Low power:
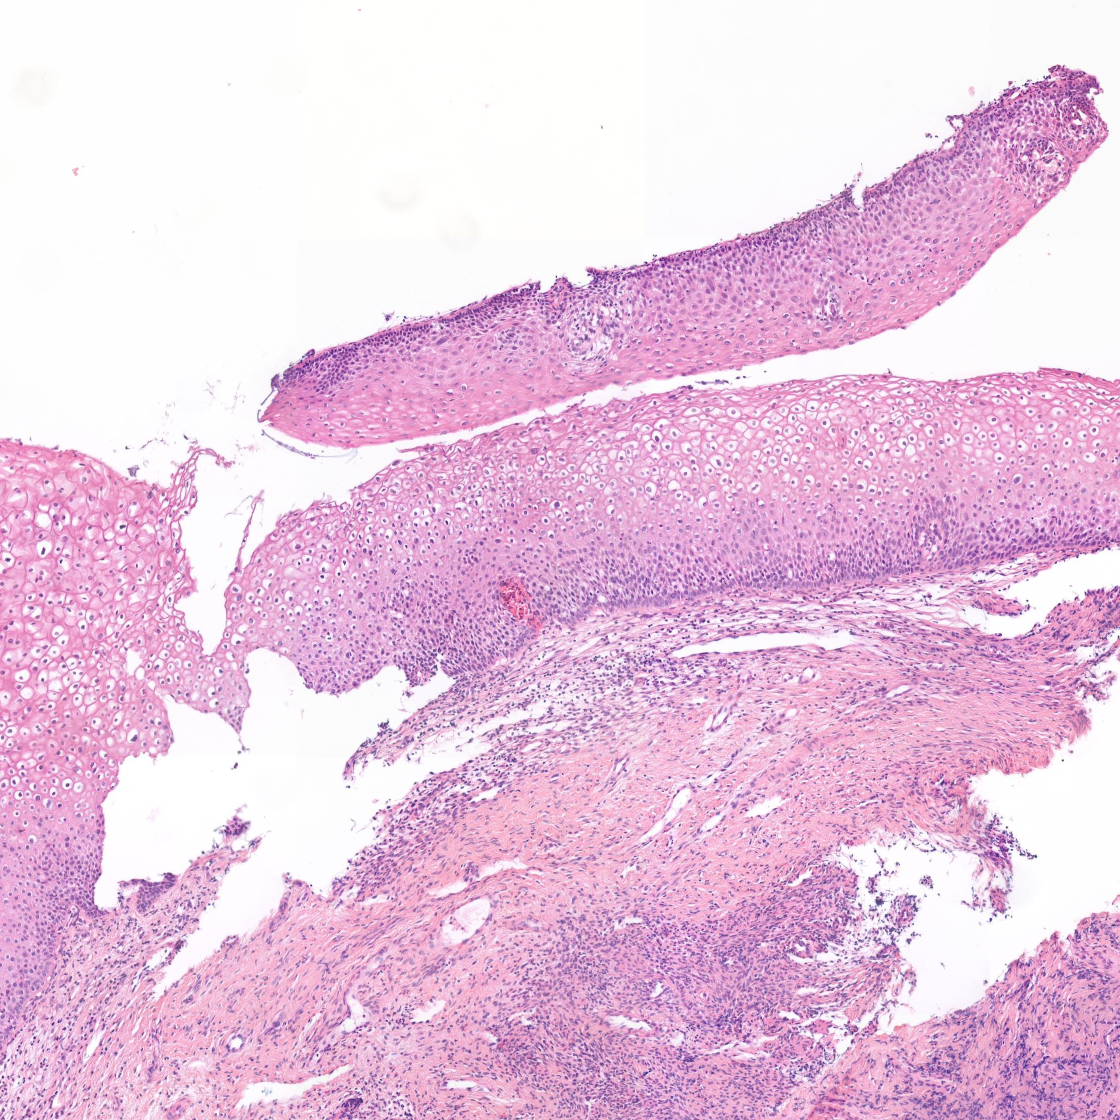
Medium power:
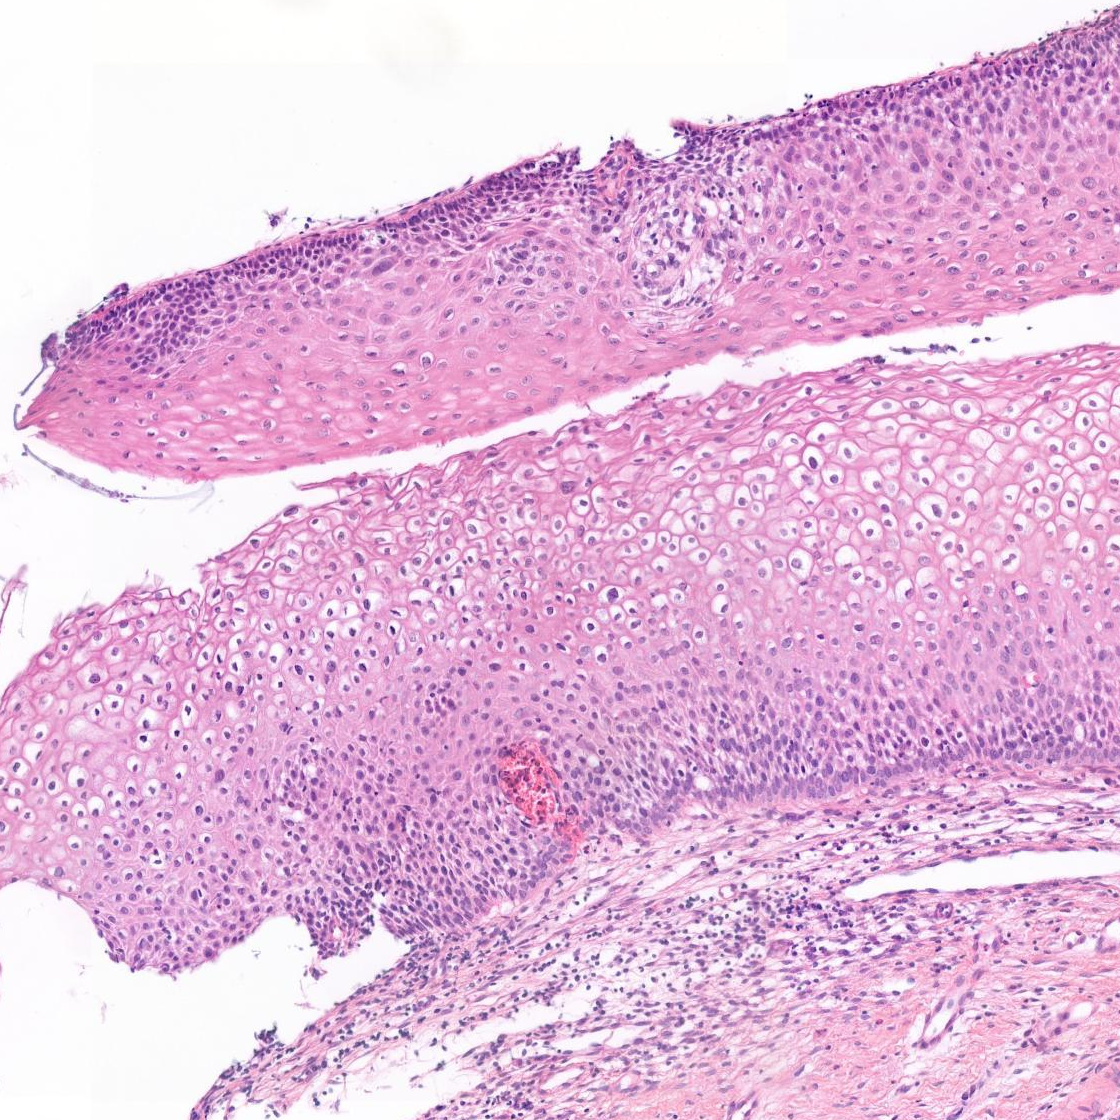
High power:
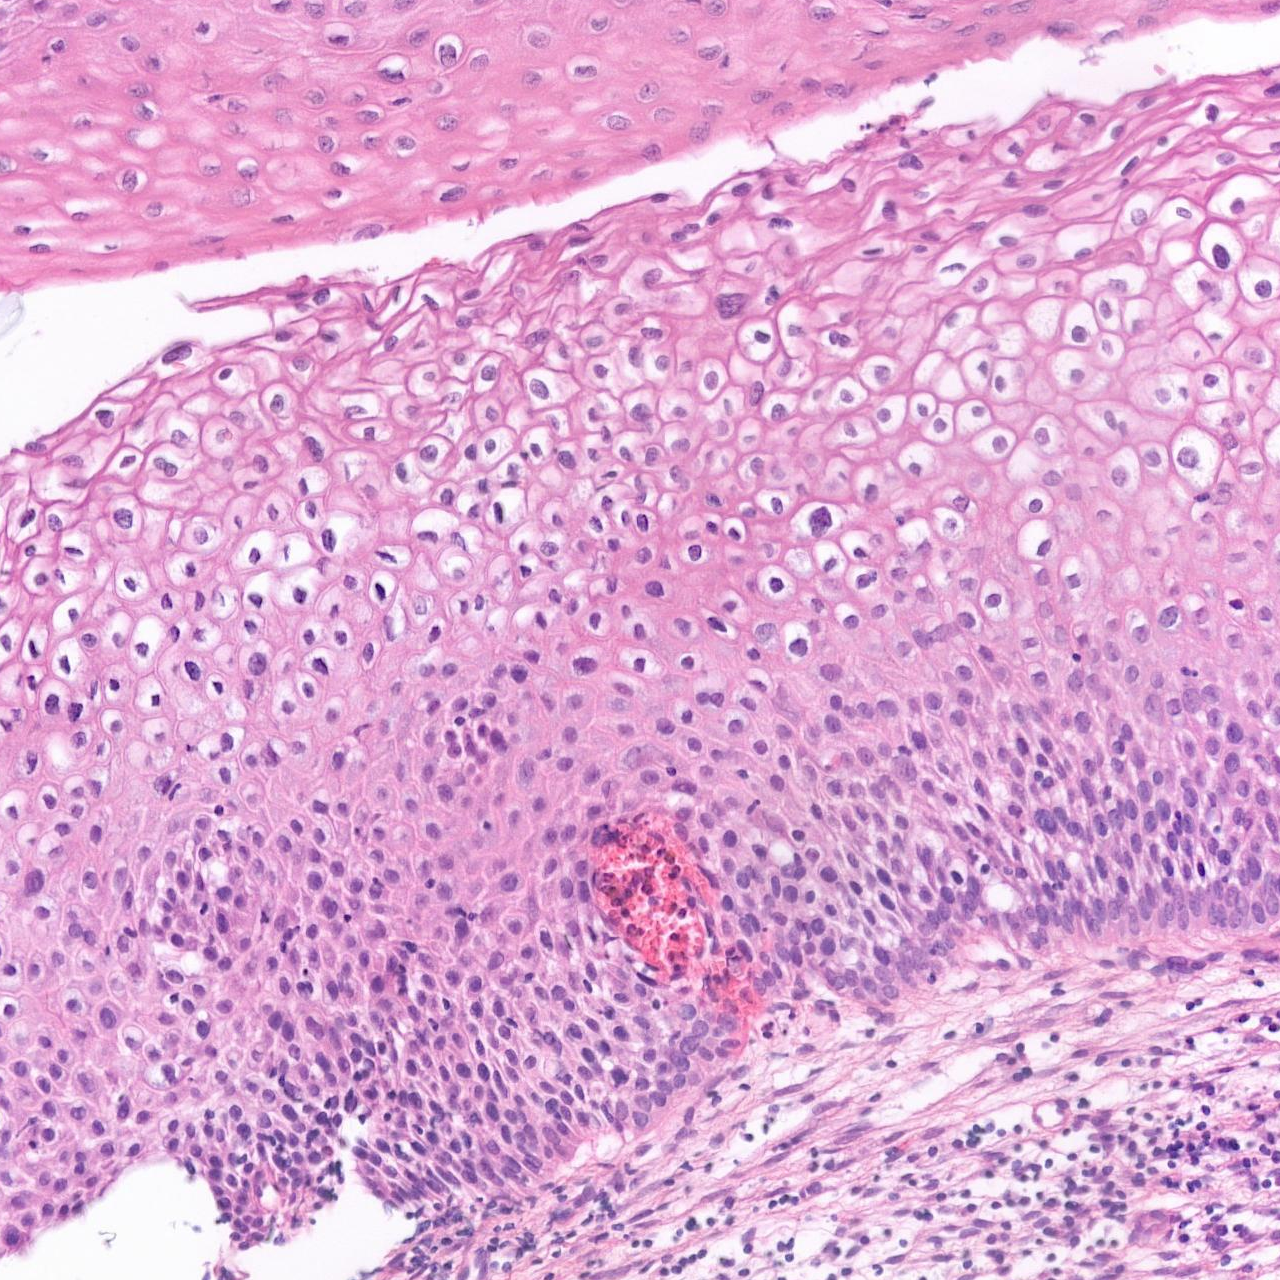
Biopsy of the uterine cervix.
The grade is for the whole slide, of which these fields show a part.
Slide grade: low-grade squamous intraepithelial lesion.